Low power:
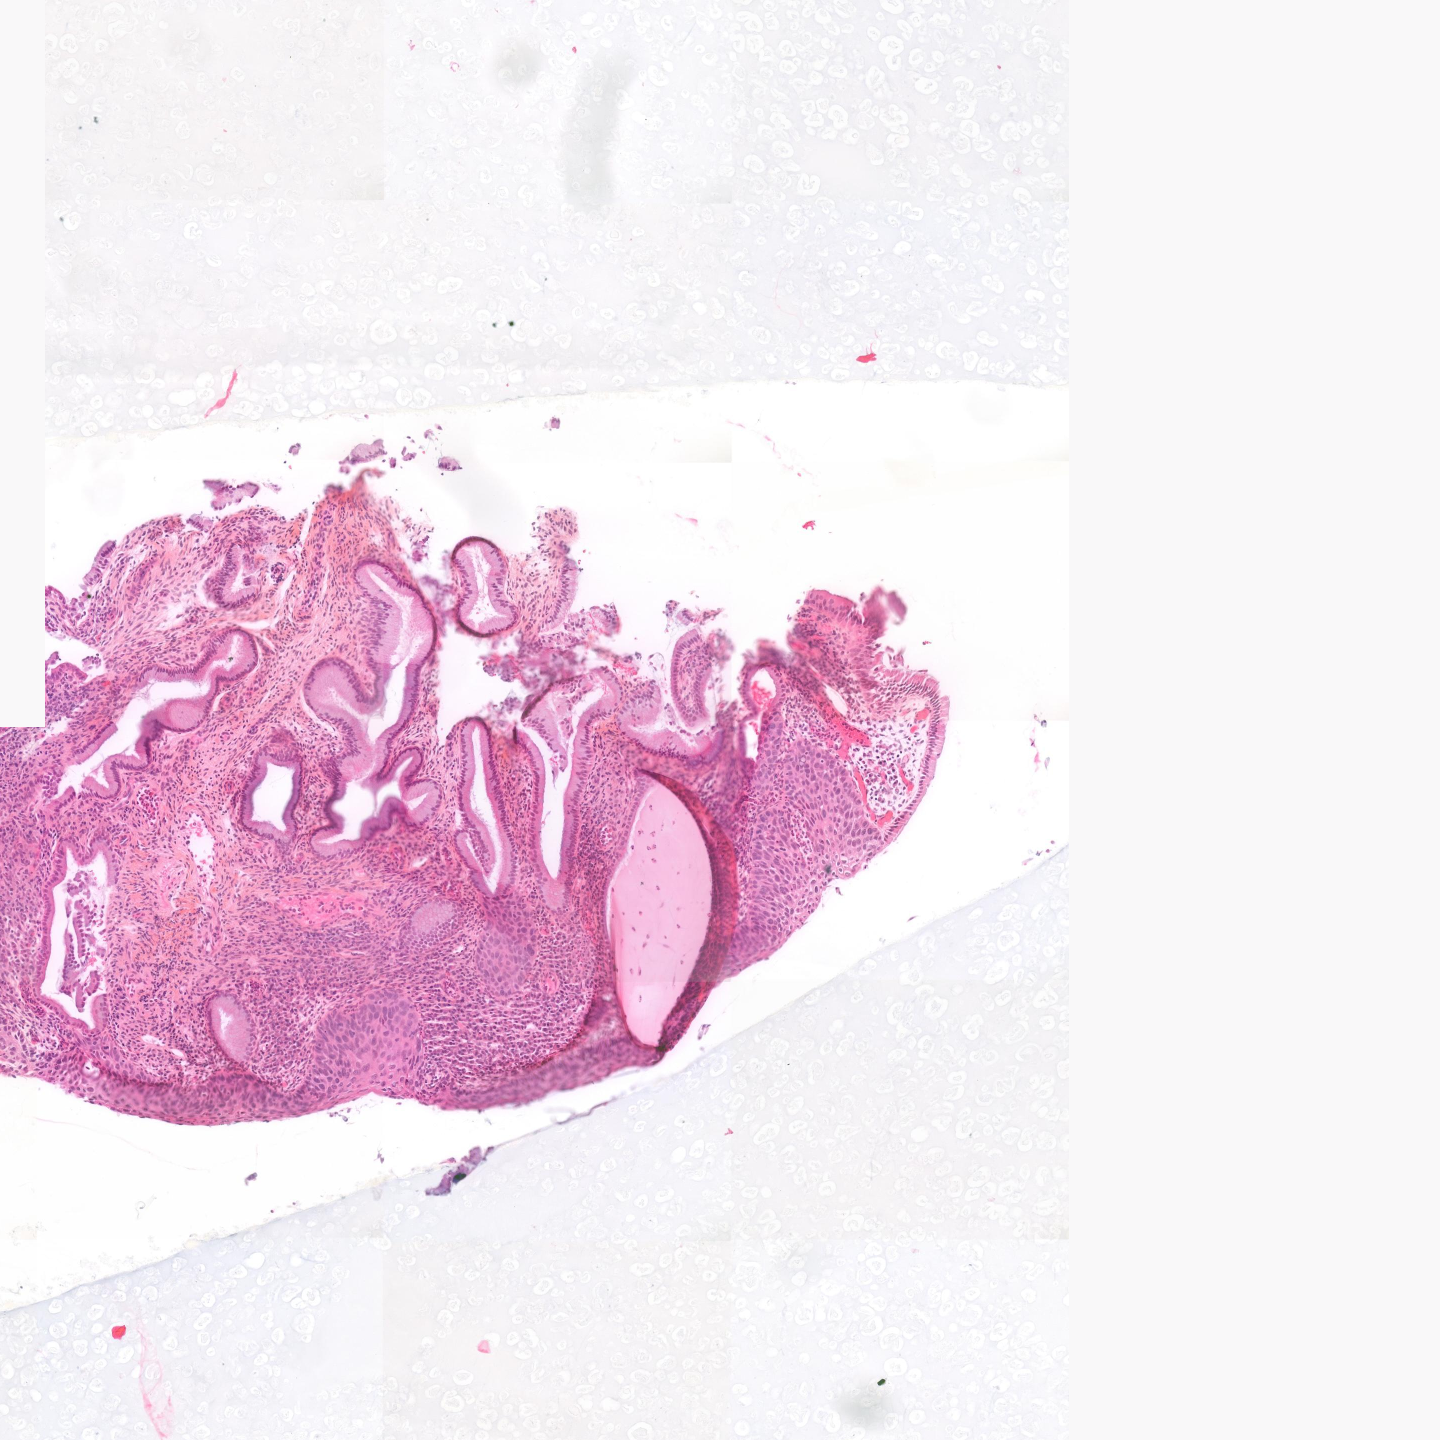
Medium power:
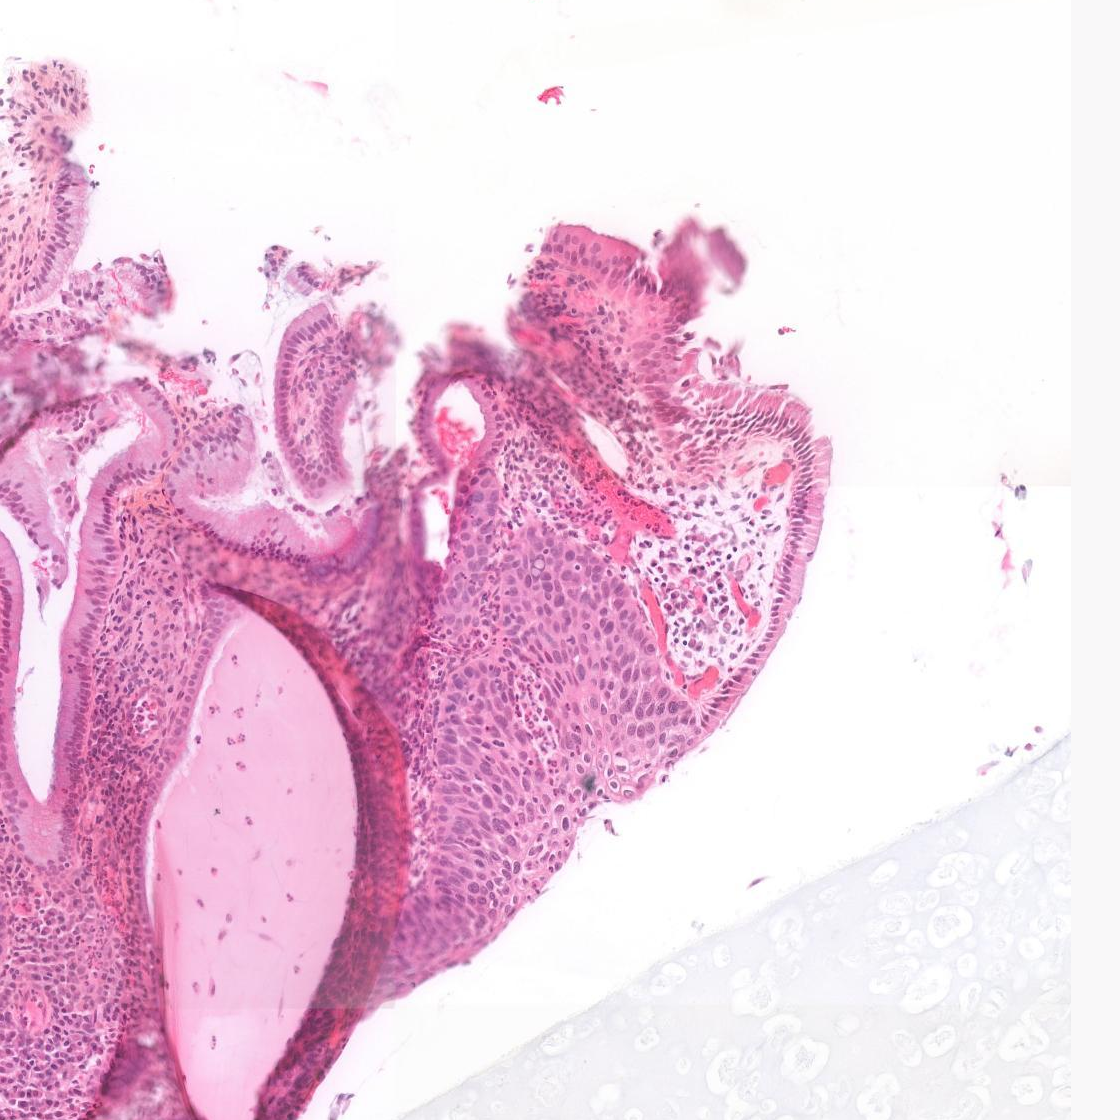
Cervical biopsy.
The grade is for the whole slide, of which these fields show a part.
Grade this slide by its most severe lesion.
Slide grade: high-grade squamous intraepithelial lesion.